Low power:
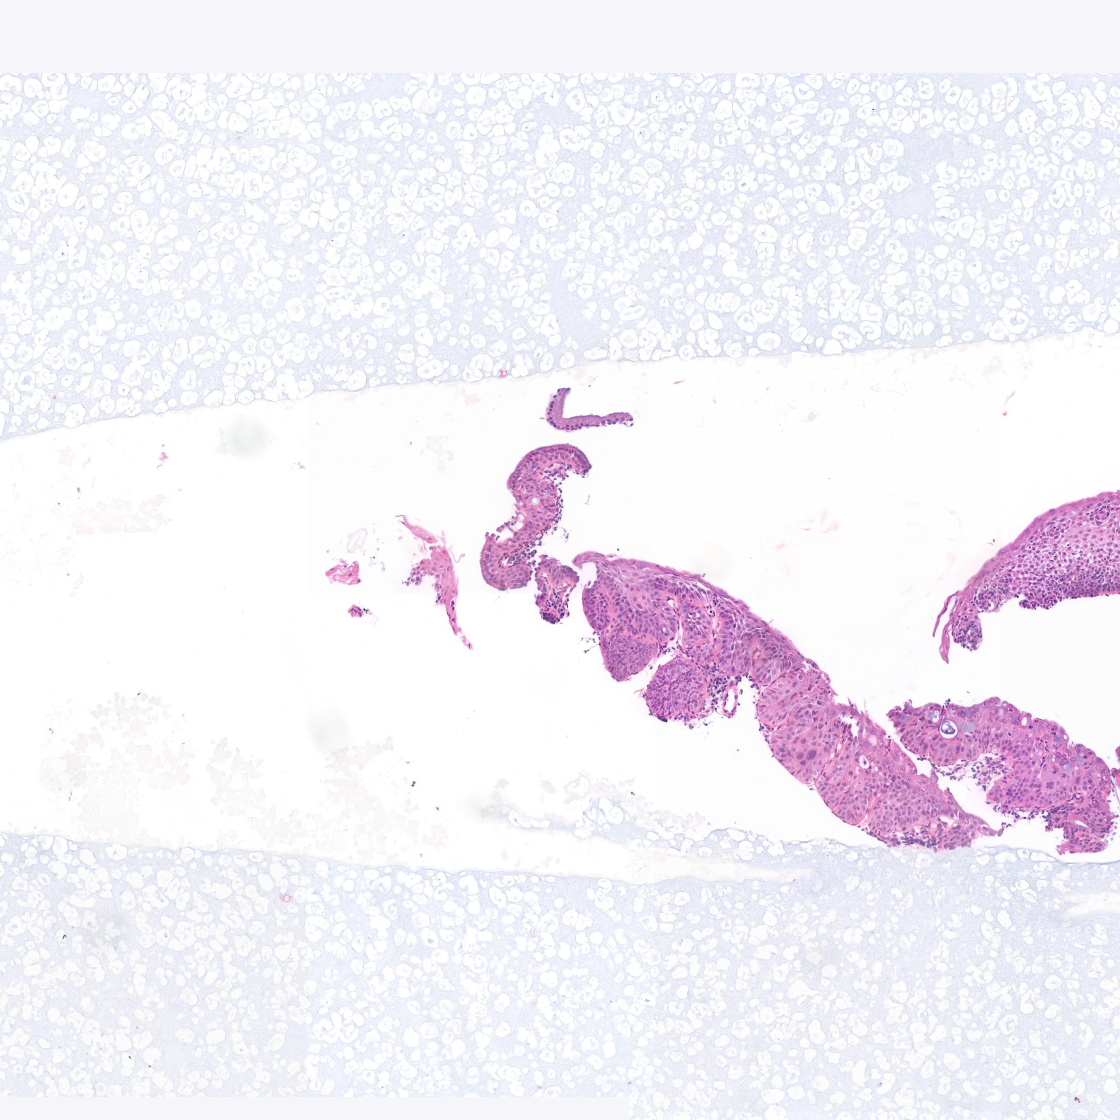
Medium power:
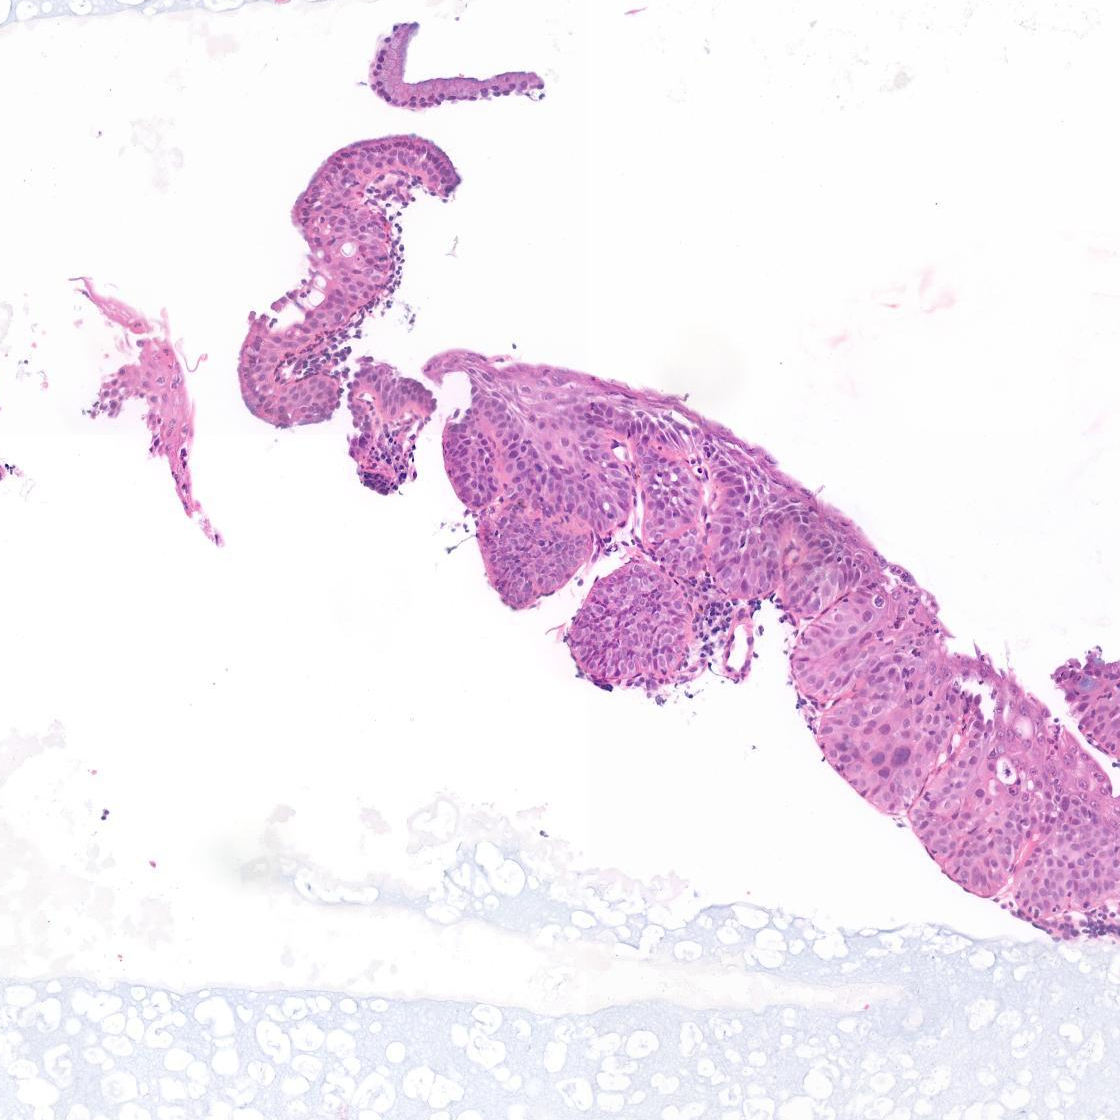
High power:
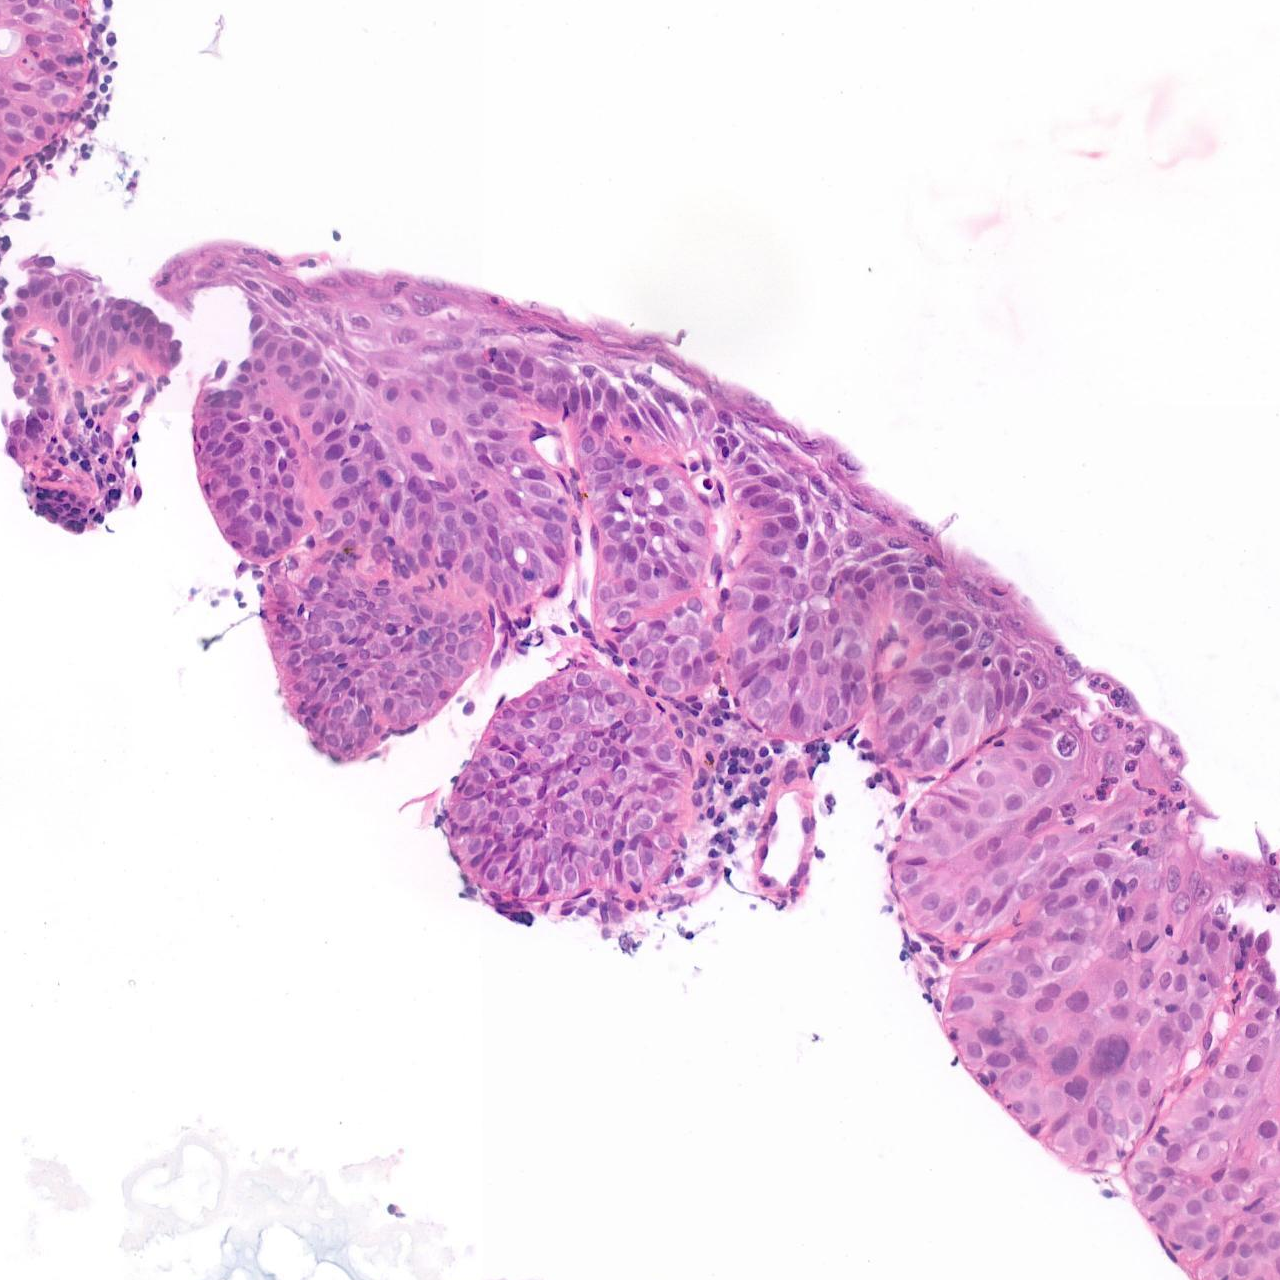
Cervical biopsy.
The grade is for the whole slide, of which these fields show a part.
Most severe finding on the slide: HSIL (high-grade squamous intraepithelial lesion).